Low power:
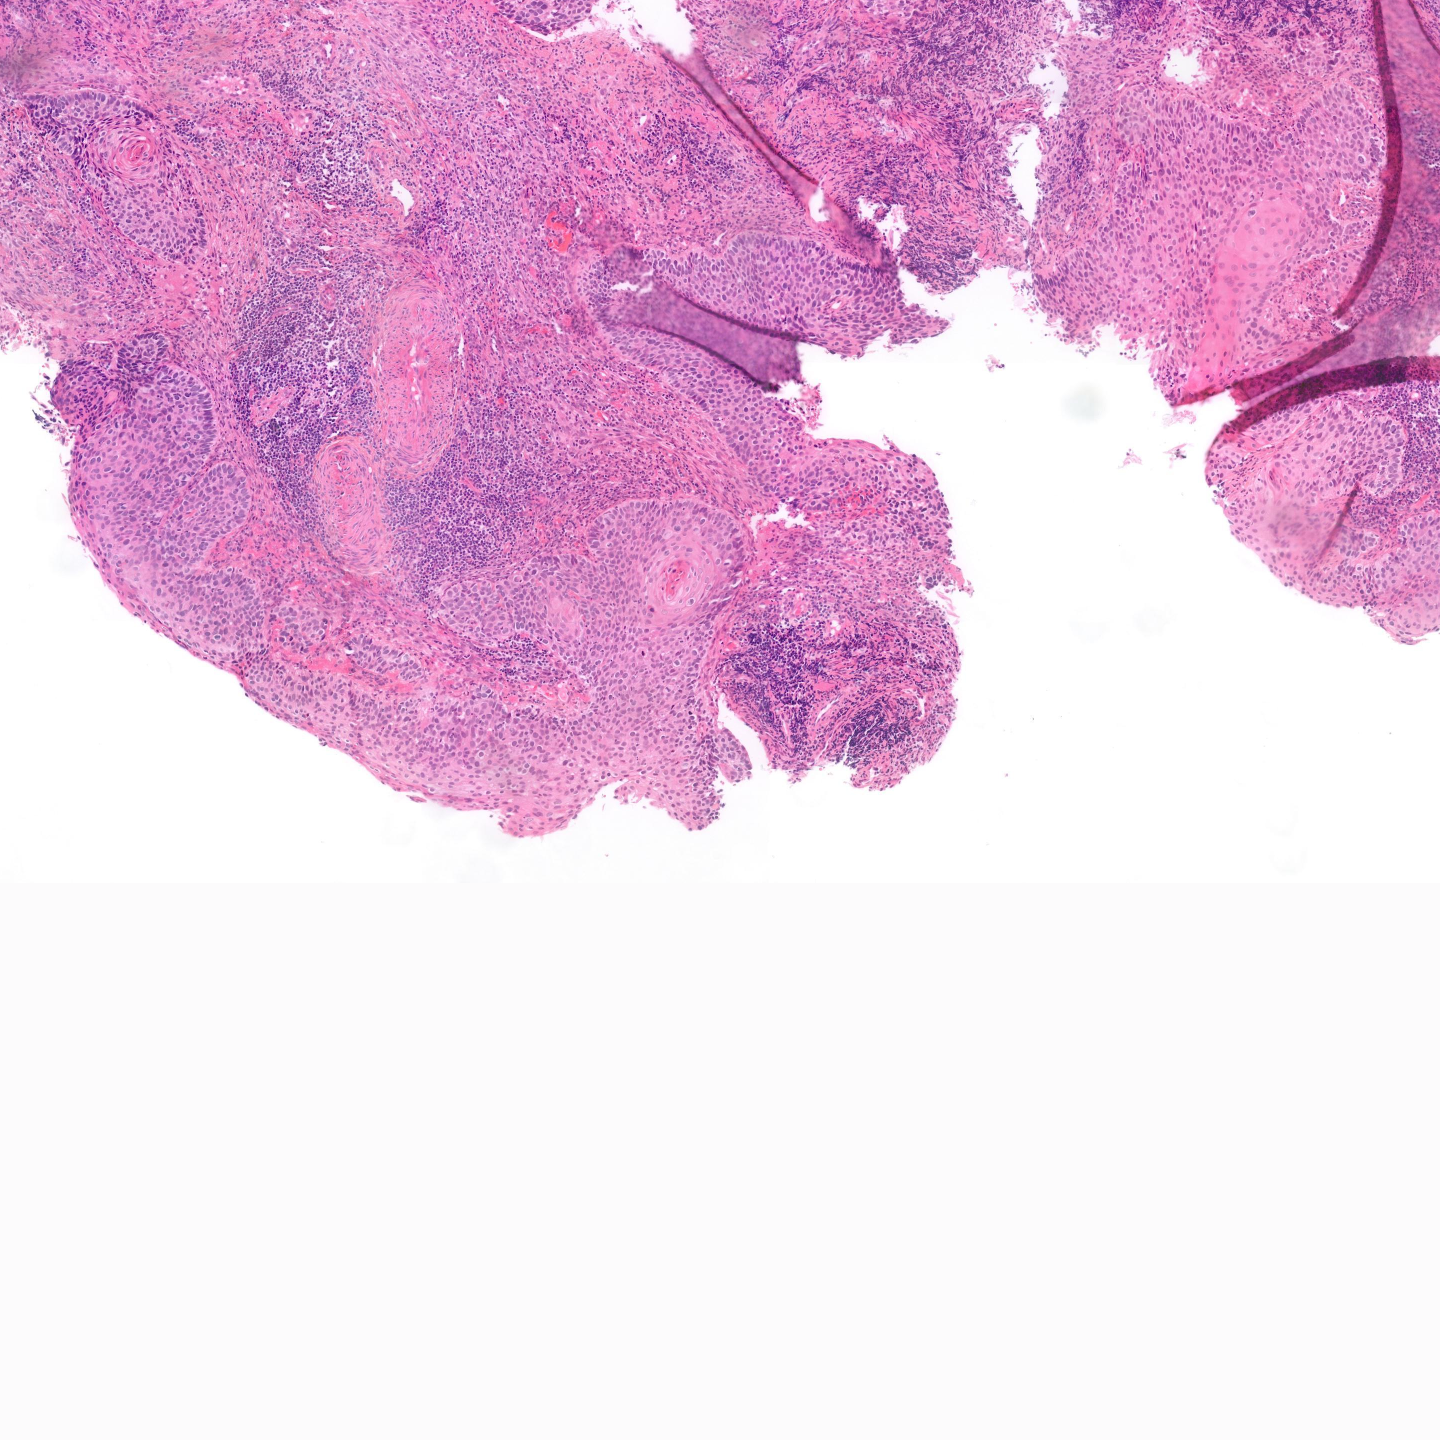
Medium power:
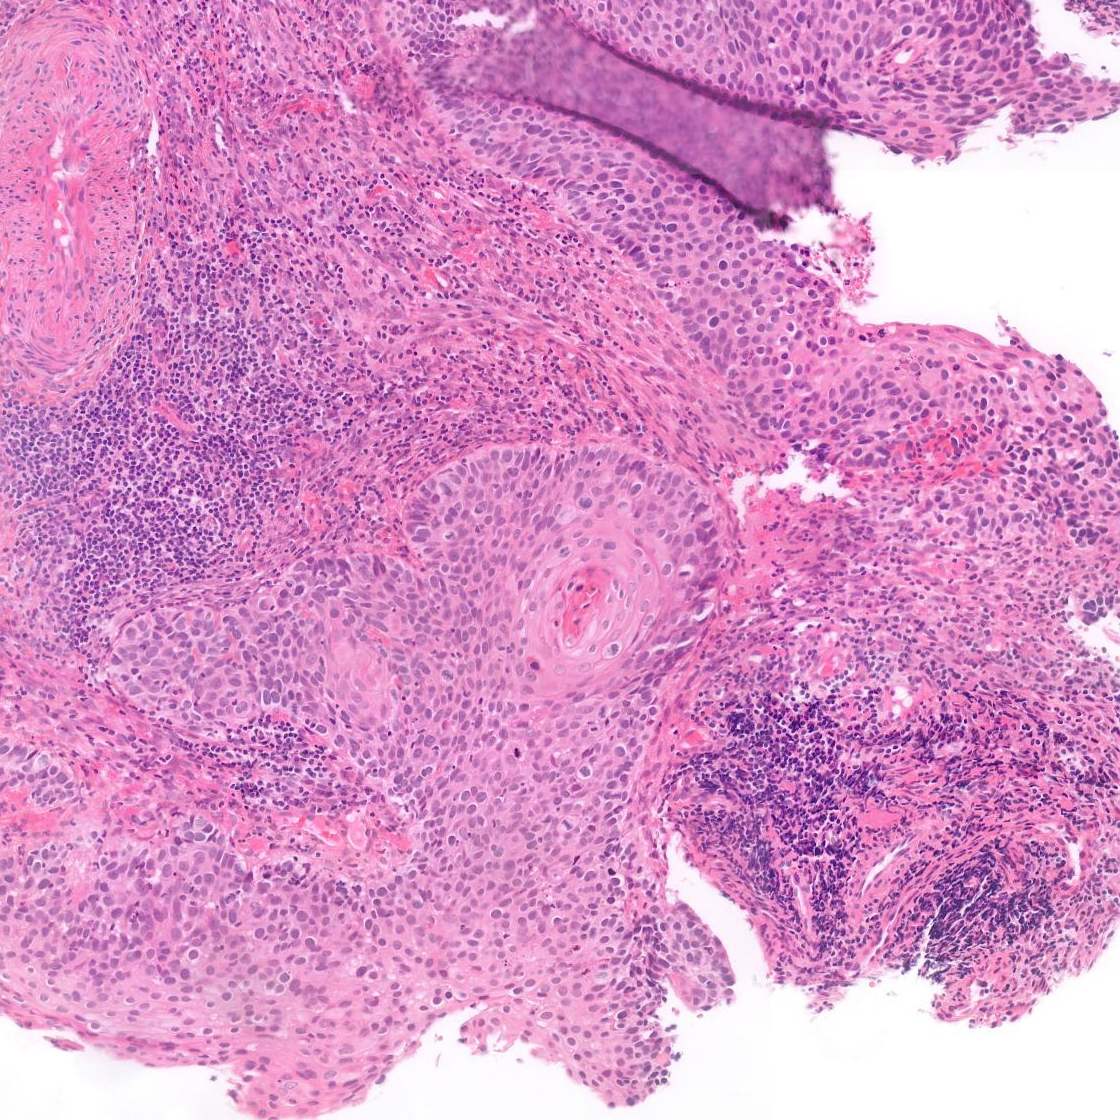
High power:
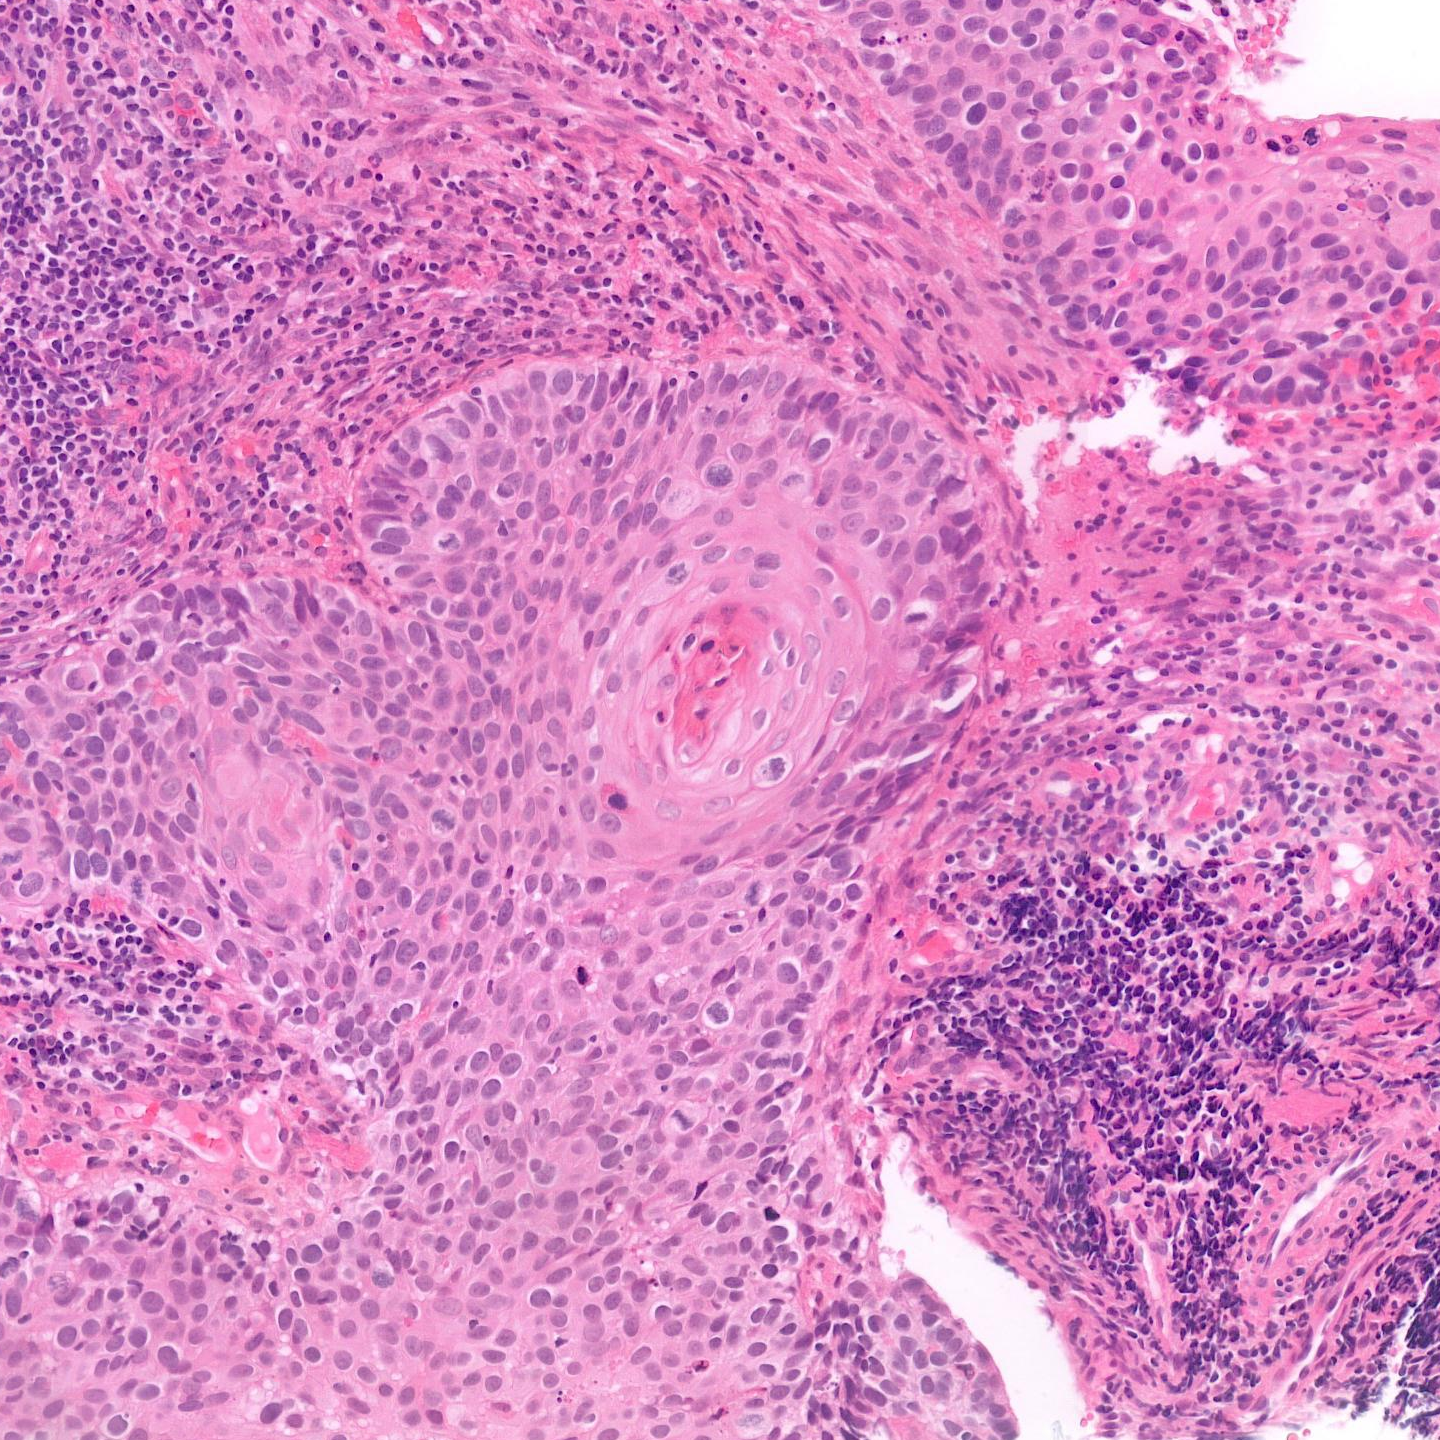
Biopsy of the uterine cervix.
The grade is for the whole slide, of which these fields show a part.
Slide grade: invasive squamous carcinoma.